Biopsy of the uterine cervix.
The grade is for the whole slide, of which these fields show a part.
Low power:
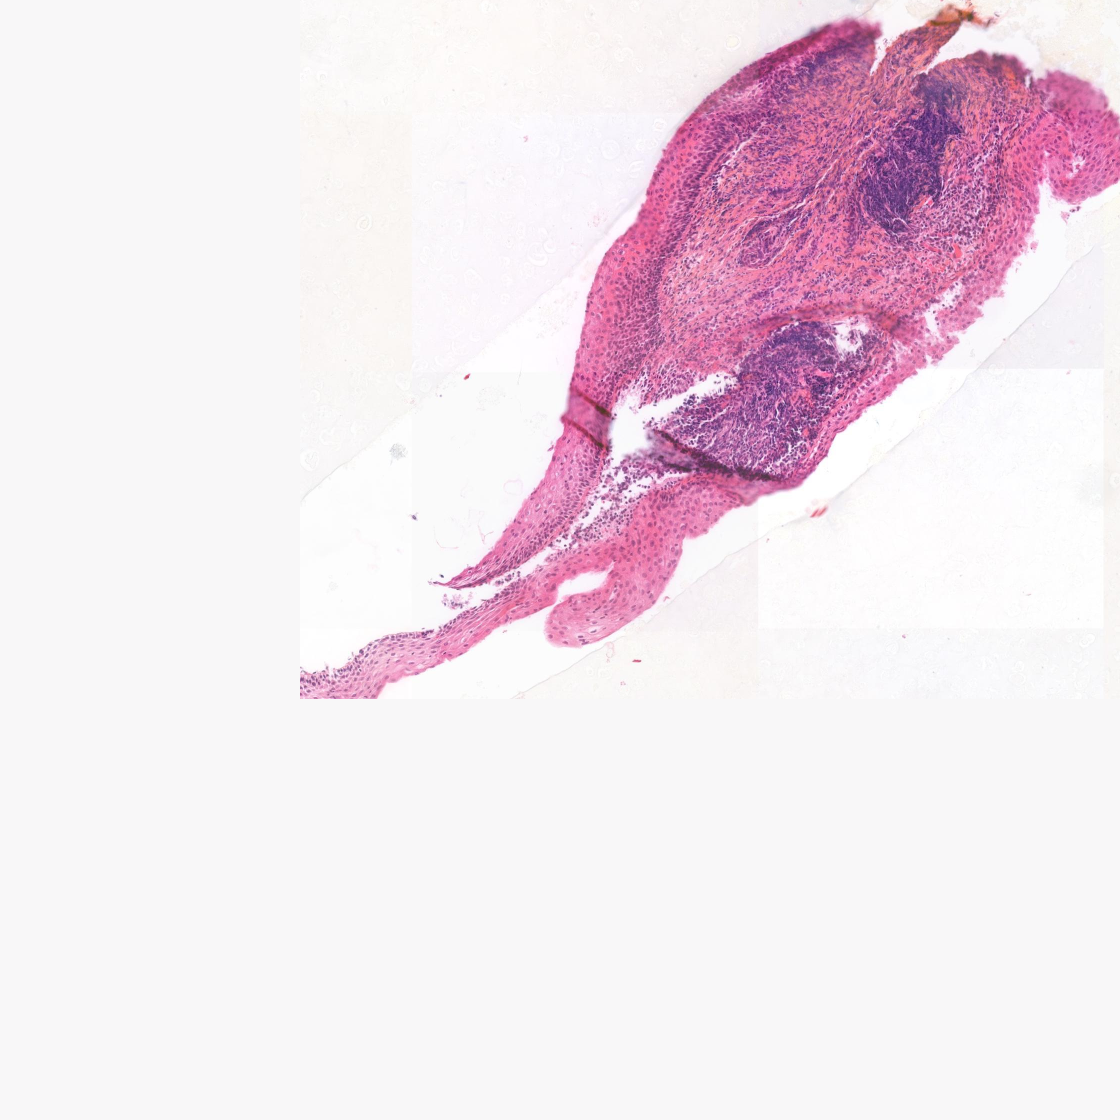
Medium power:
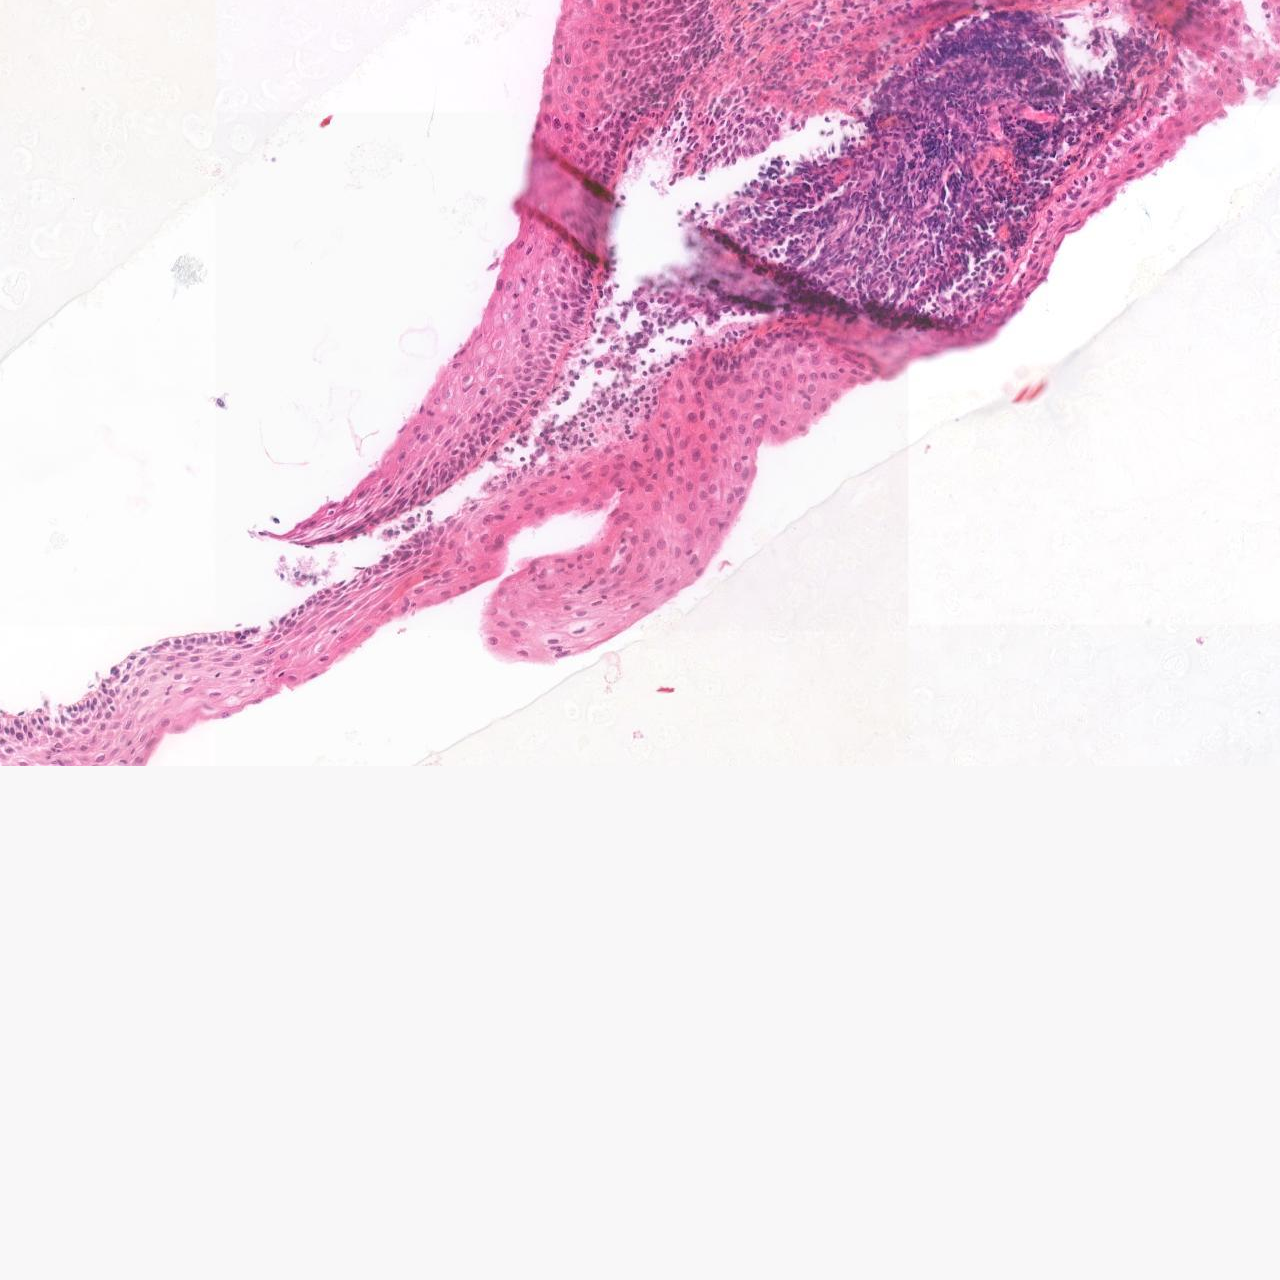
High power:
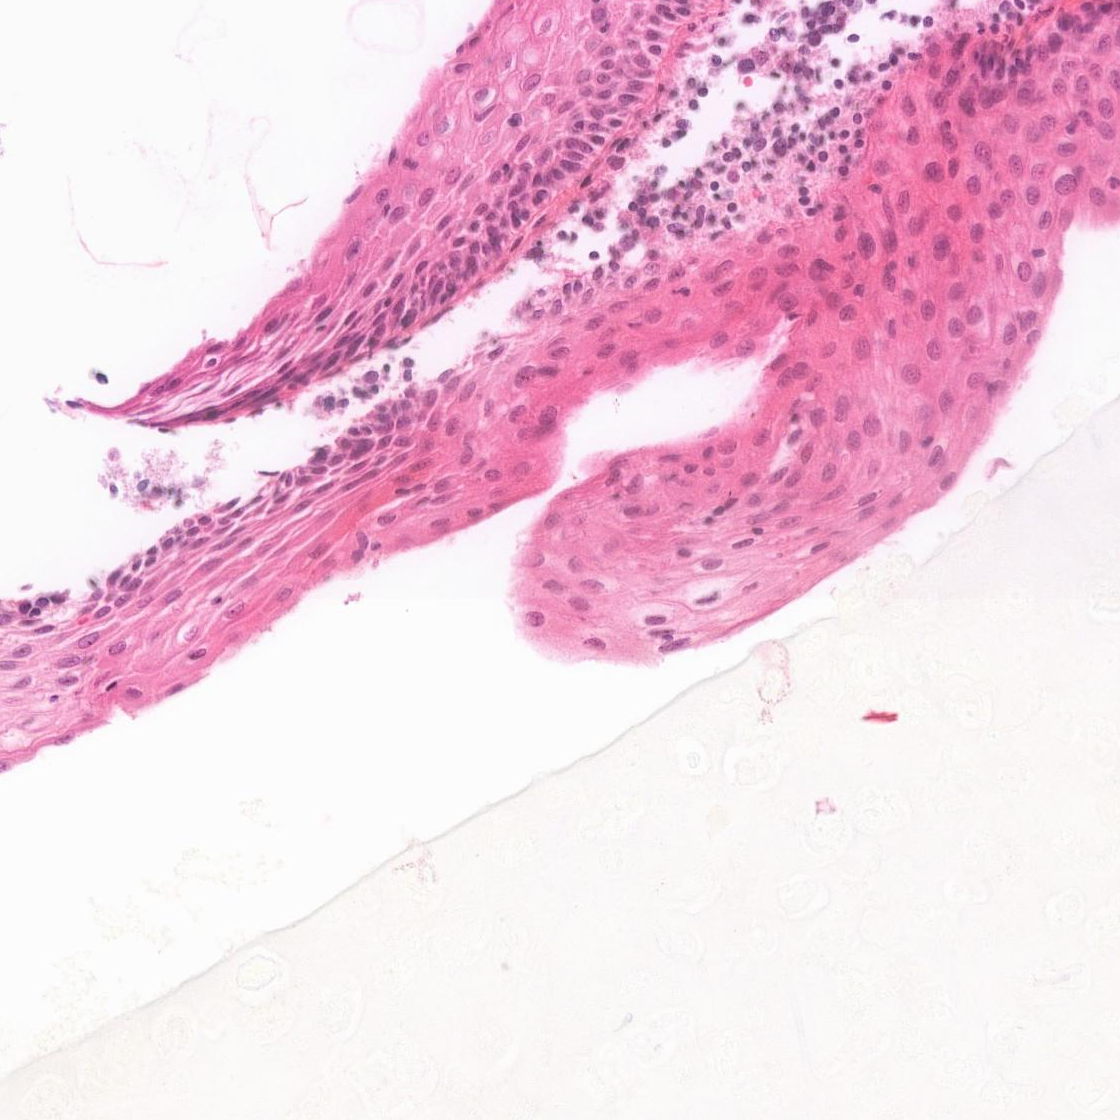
Most severe finding on the slide: benign.